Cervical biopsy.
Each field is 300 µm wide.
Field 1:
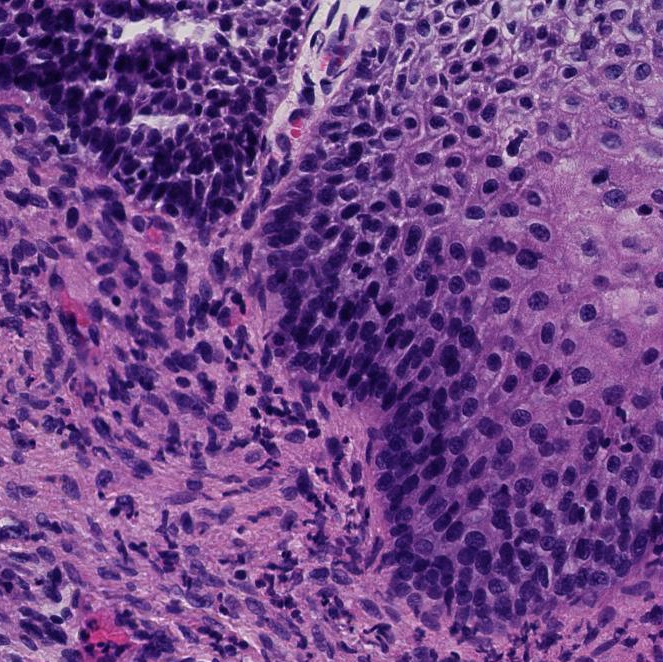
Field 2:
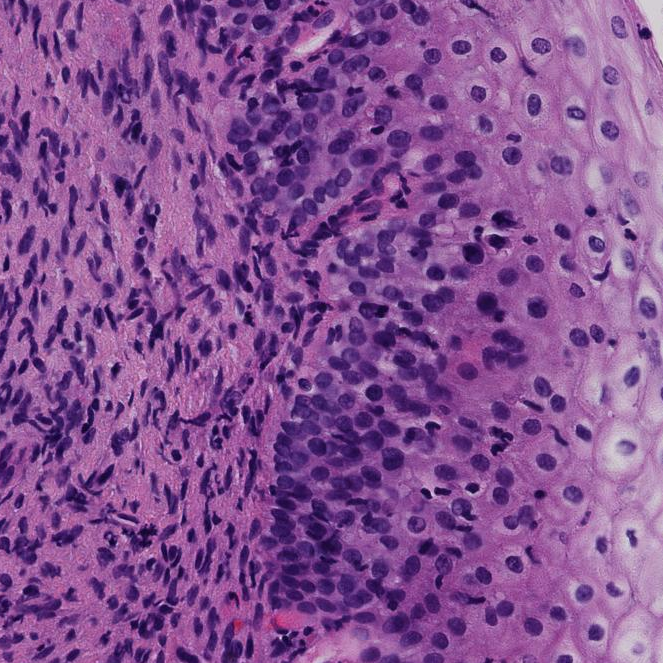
Field 1: benign.
Field 2: benign.